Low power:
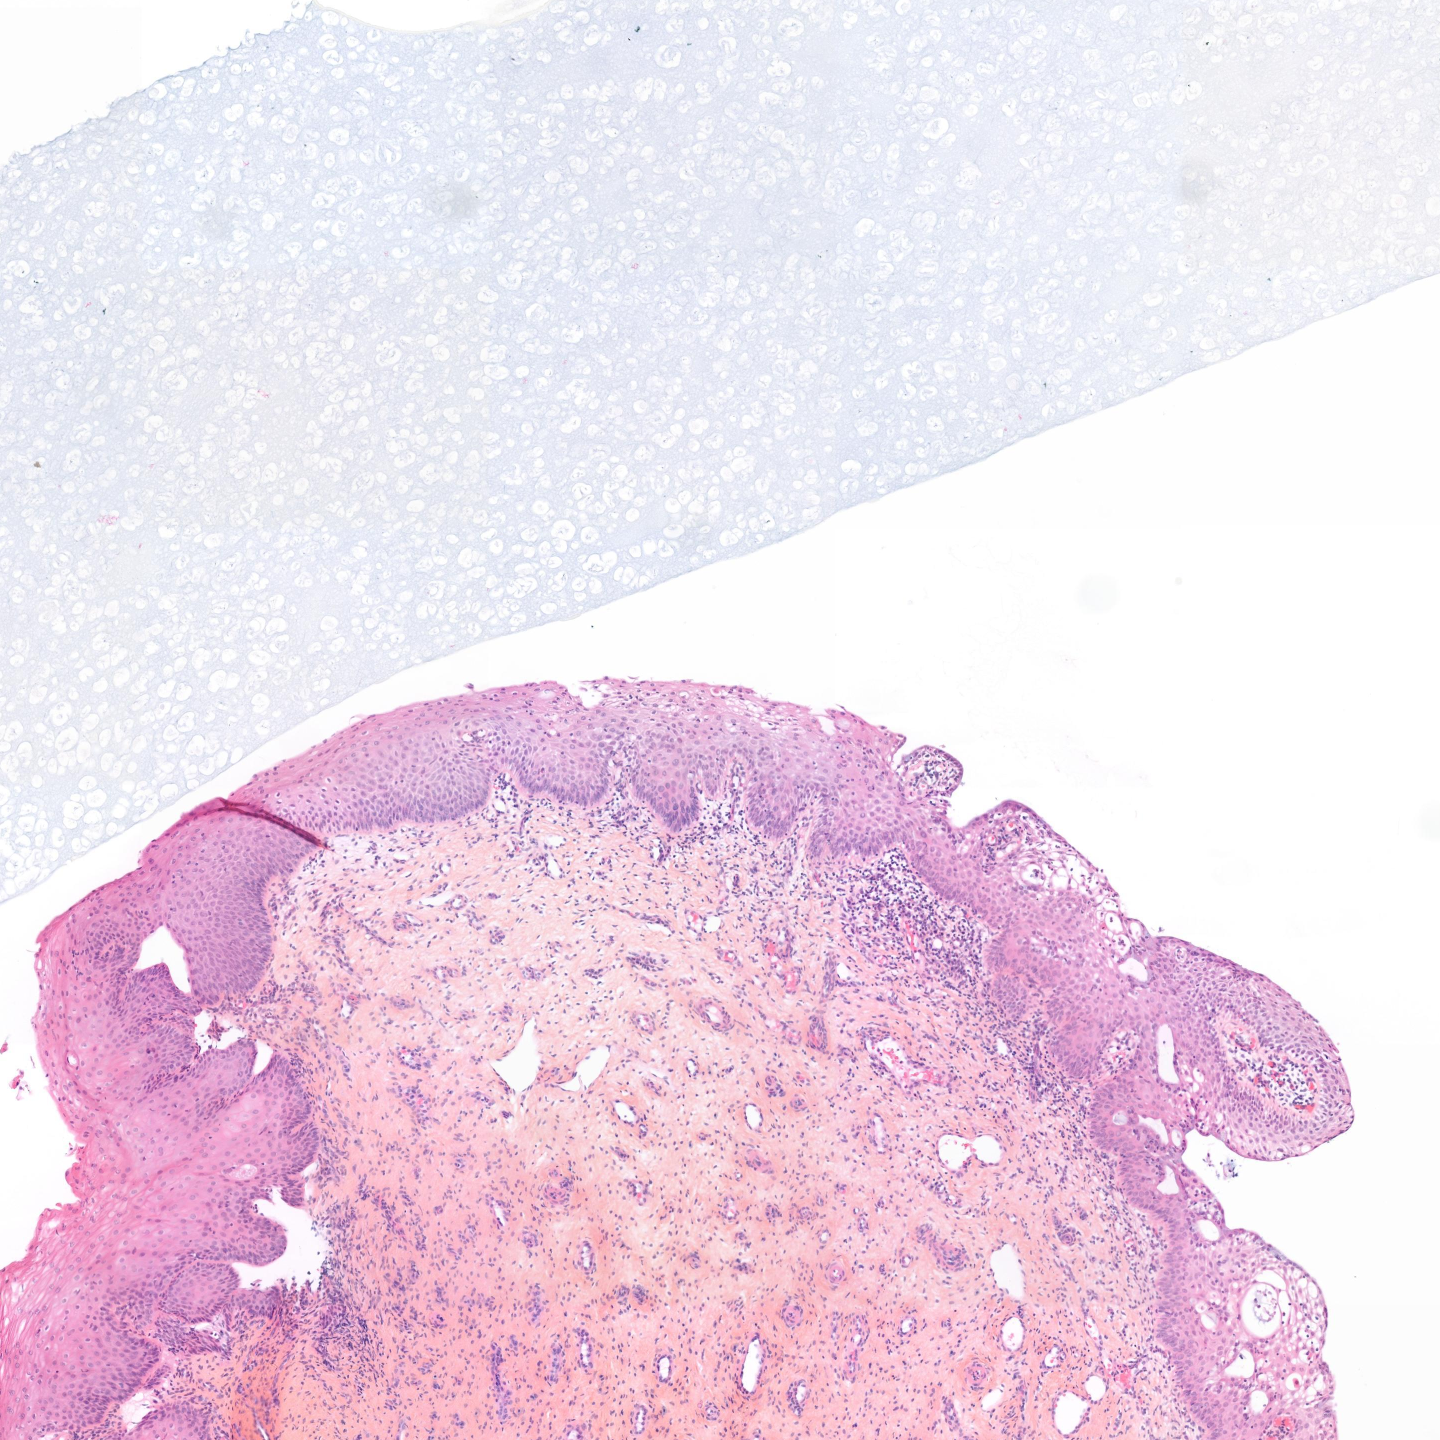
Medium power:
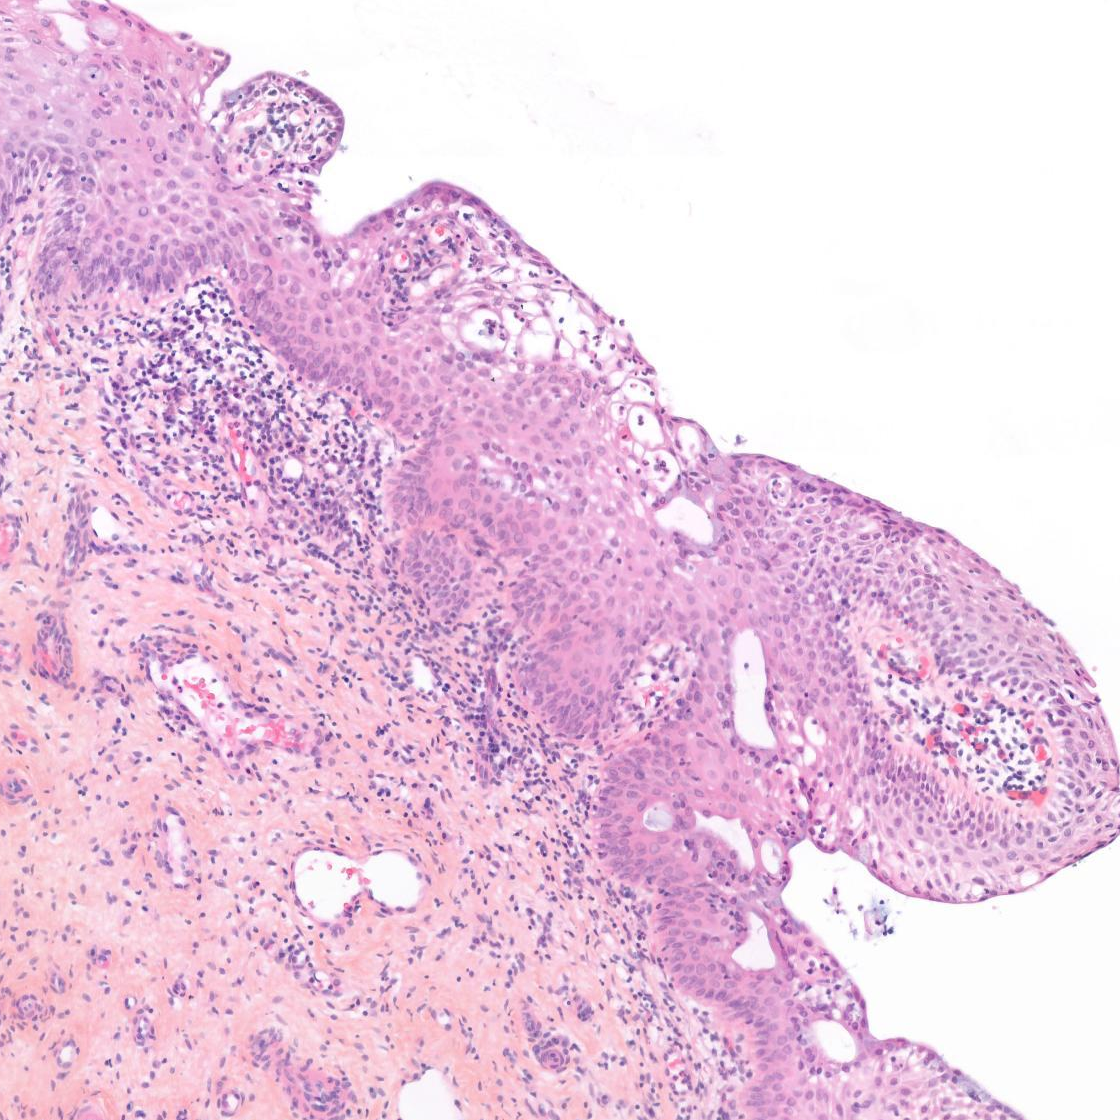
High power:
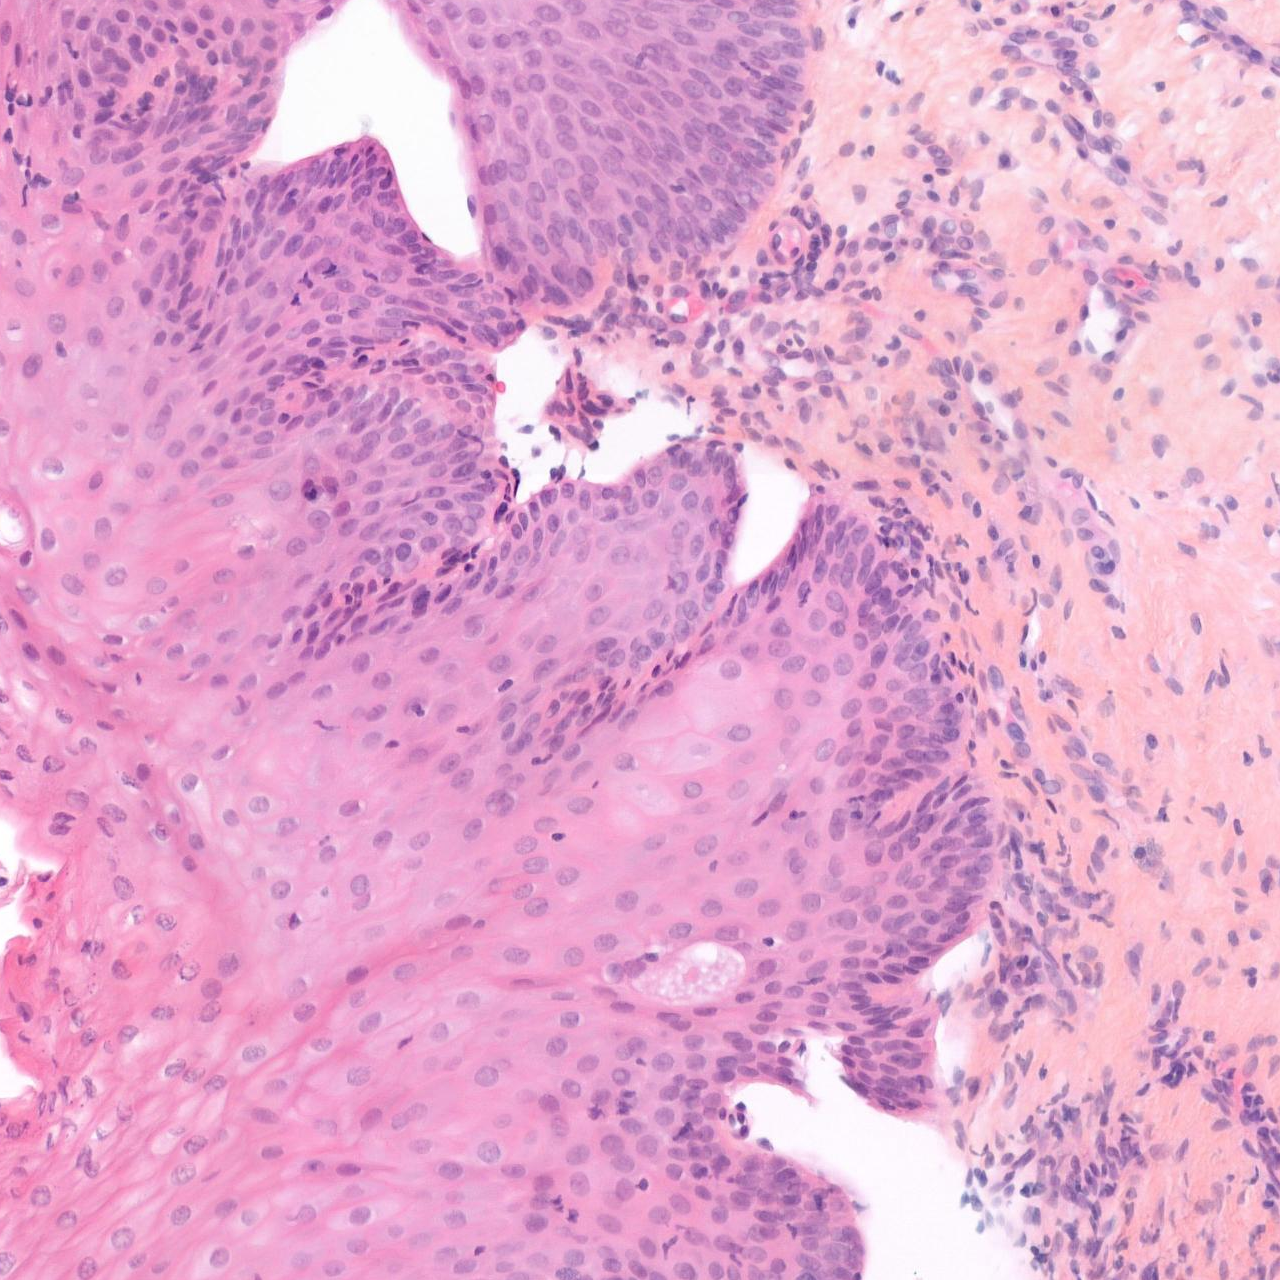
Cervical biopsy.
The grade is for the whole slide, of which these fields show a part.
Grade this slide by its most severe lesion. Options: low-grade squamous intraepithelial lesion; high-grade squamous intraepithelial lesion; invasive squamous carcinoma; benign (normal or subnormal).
Benign (normal or subnormal).